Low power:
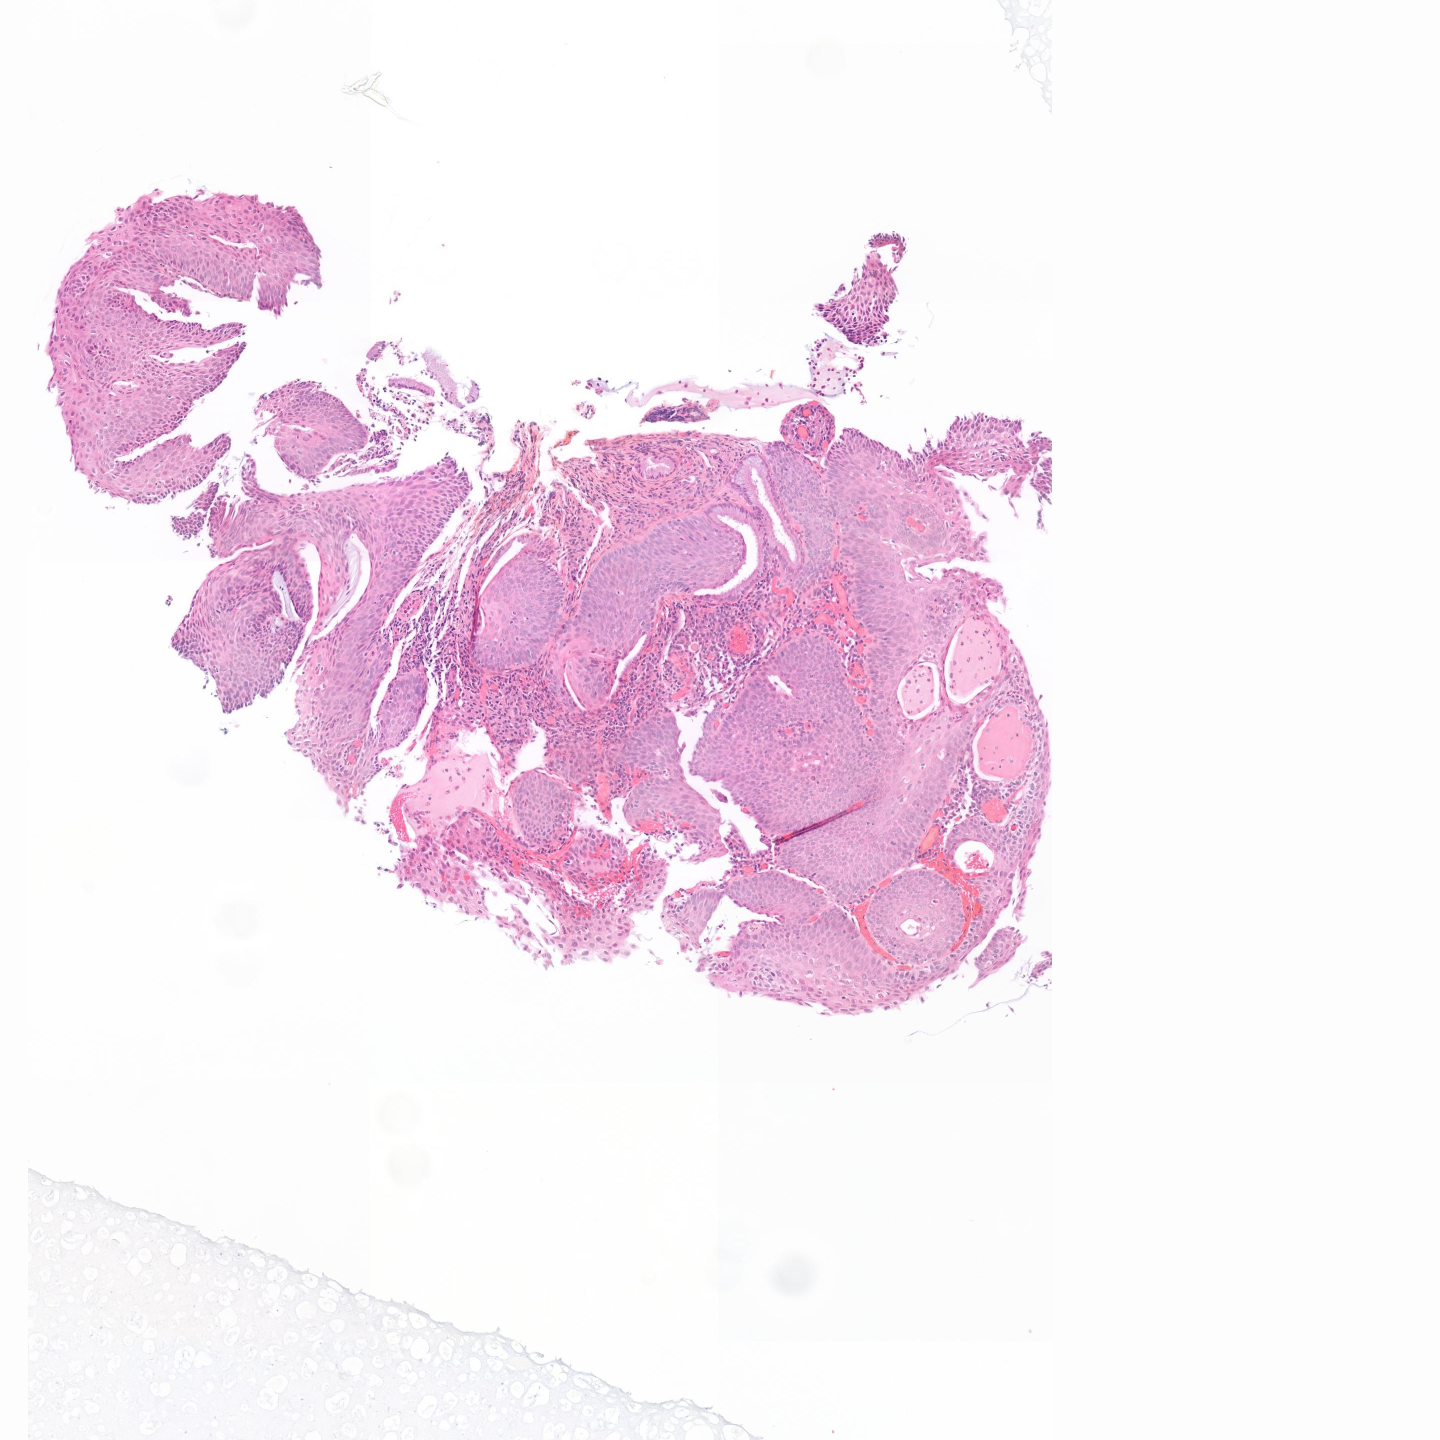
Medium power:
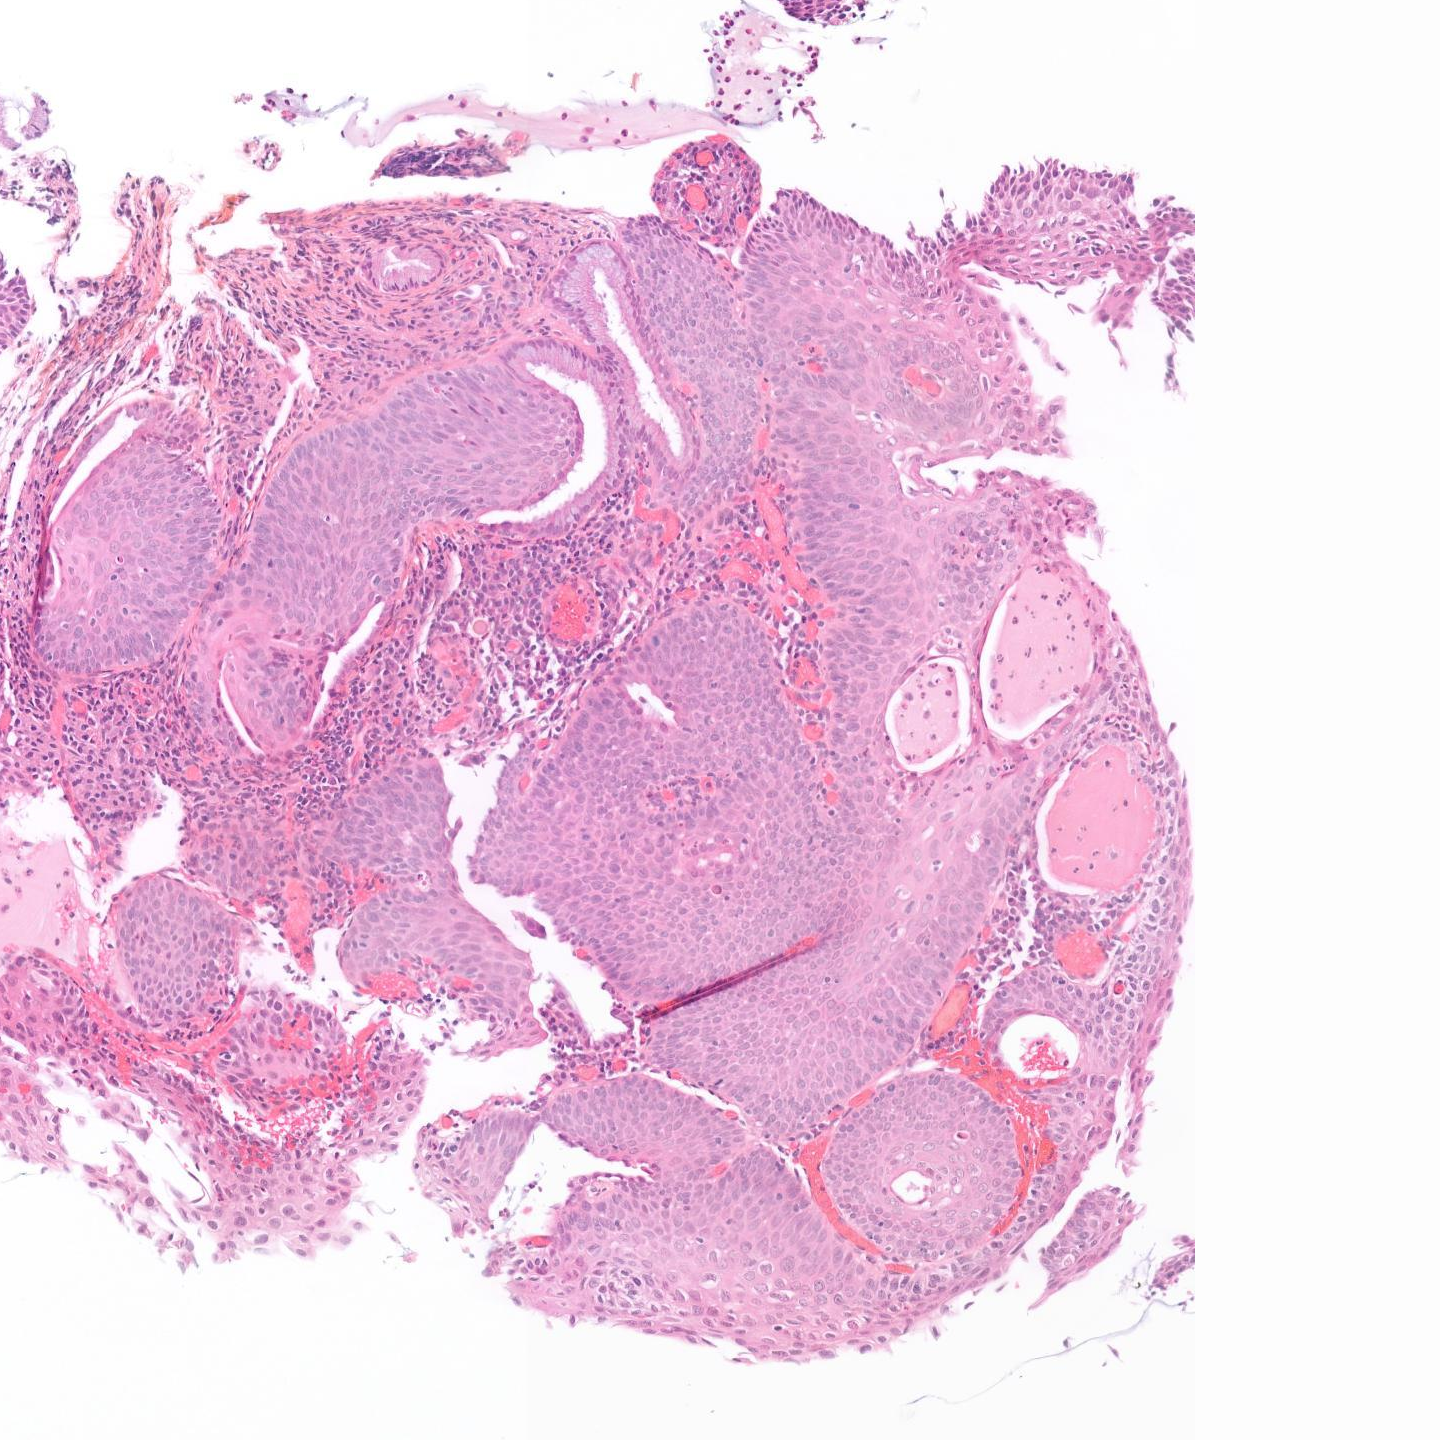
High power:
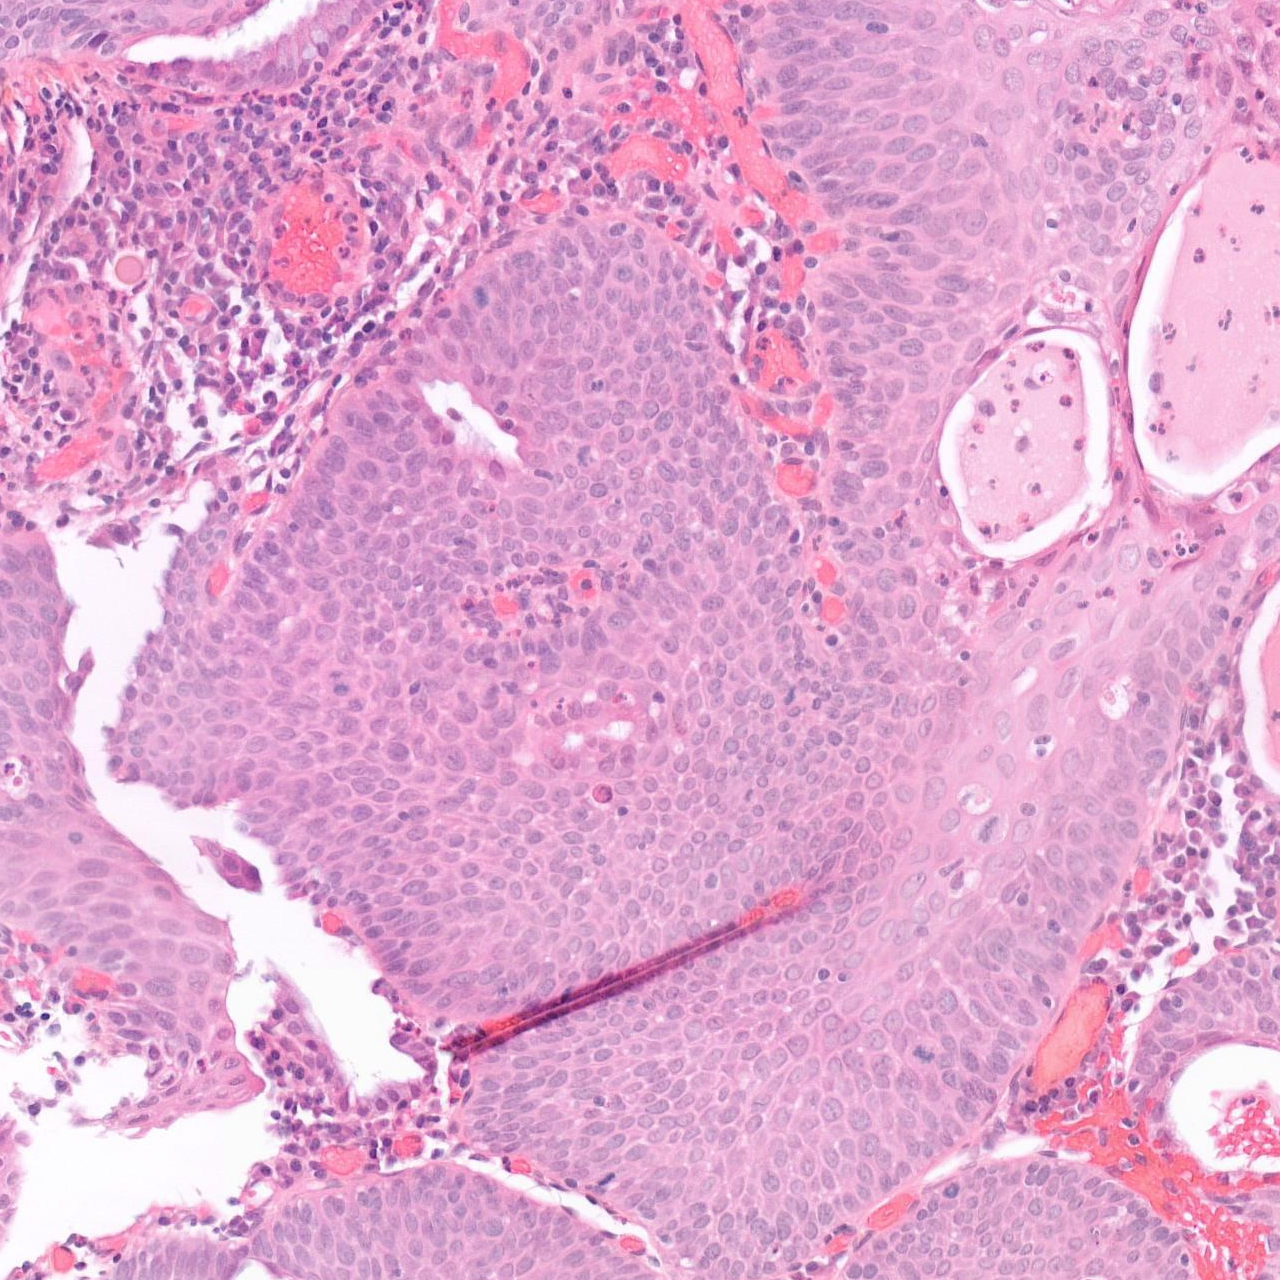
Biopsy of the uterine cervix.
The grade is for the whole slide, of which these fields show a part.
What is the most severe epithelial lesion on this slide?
Slide grade: high-grade squamous intraepithelial lesion.